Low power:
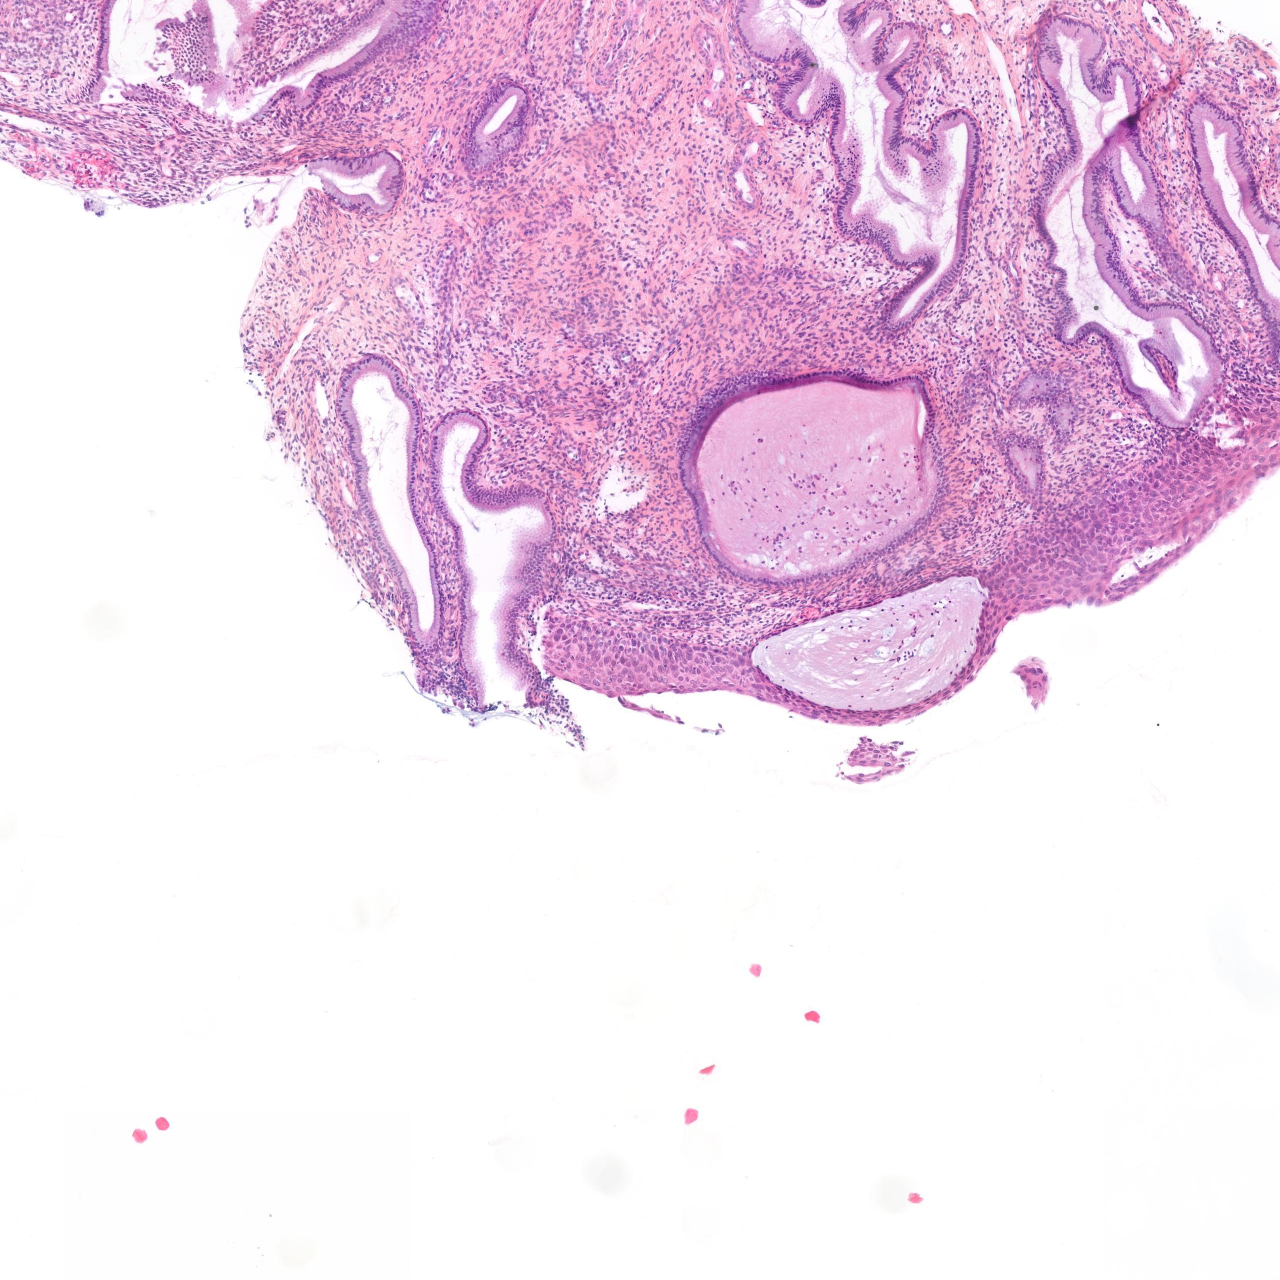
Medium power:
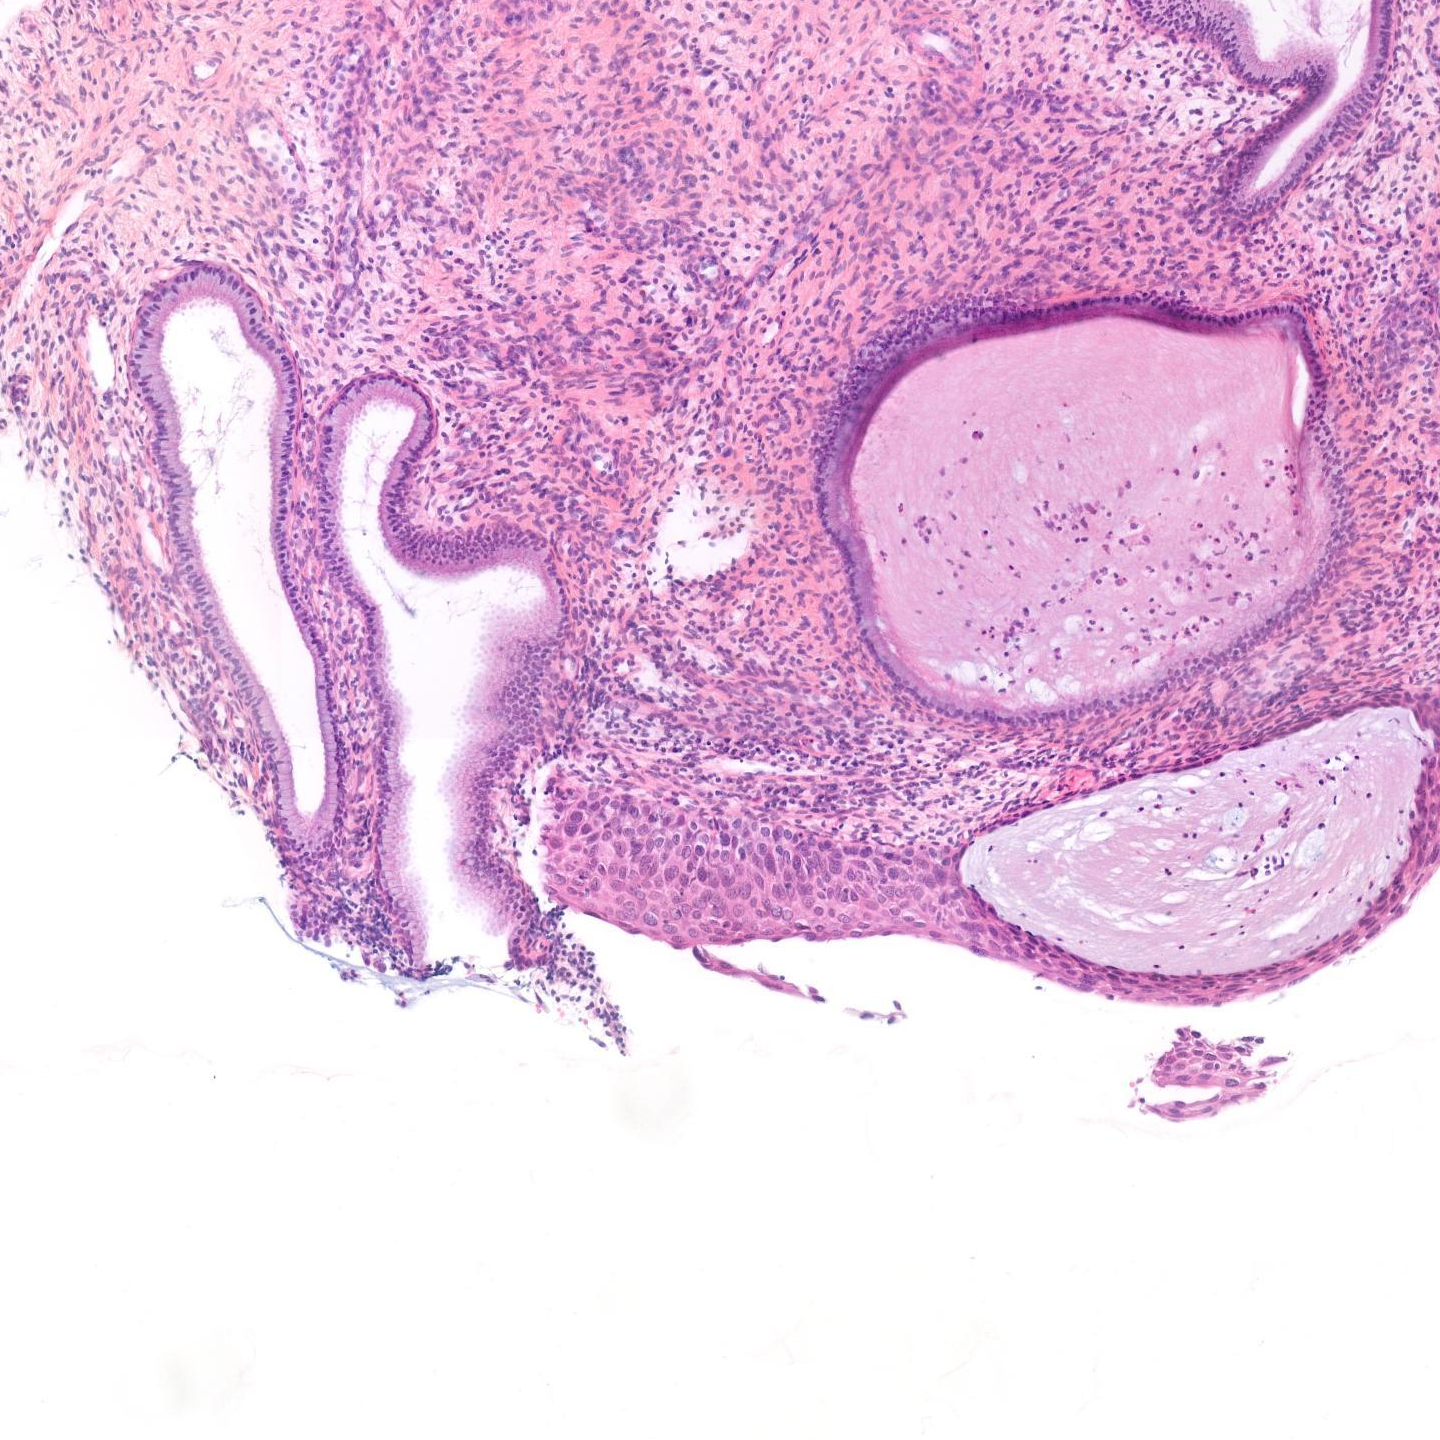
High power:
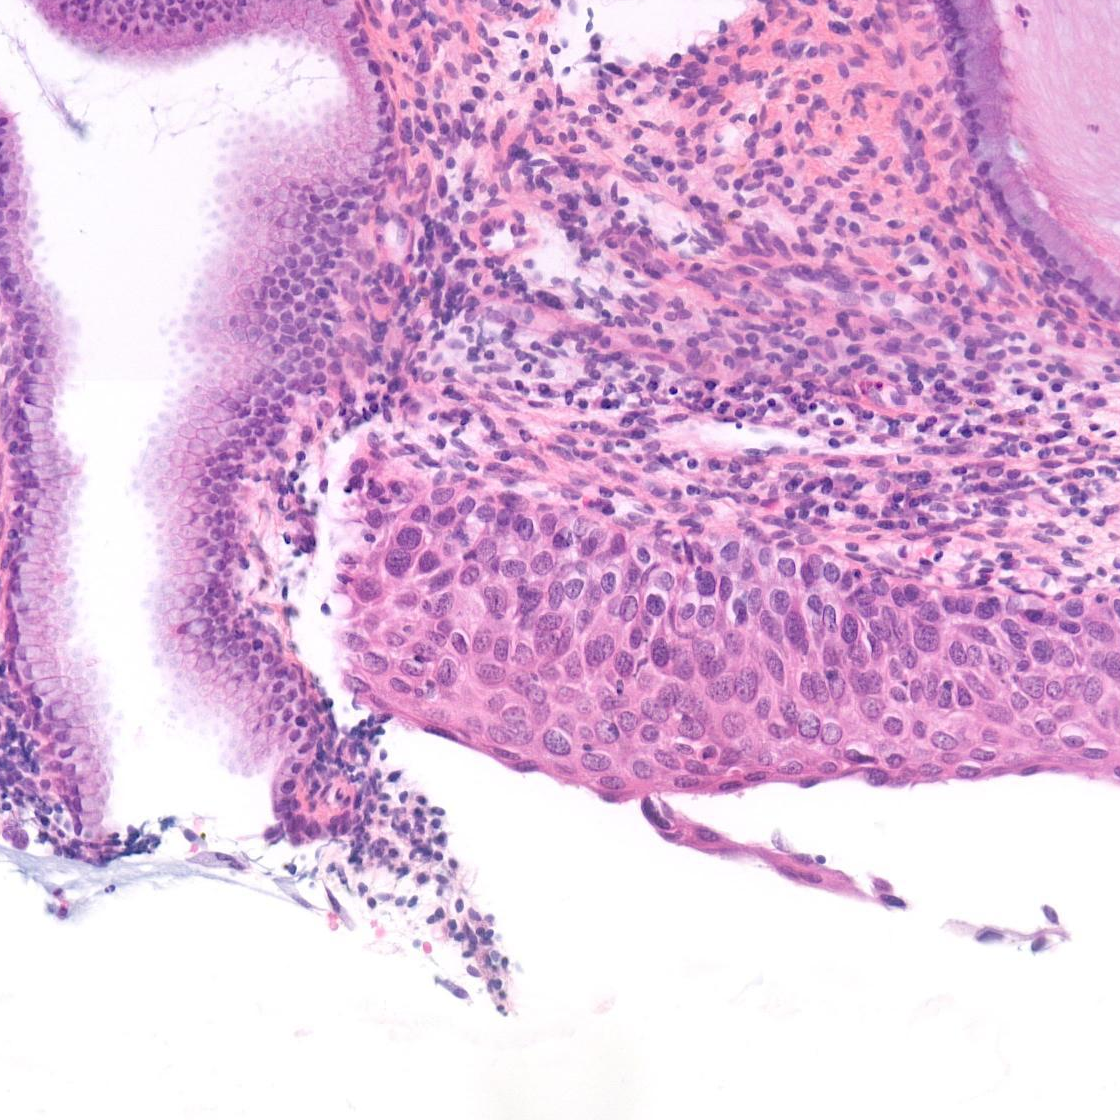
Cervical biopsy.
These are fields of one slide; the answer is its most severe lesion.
Slide grade: HSIL (high-grade squamous intraepithelial lesion).